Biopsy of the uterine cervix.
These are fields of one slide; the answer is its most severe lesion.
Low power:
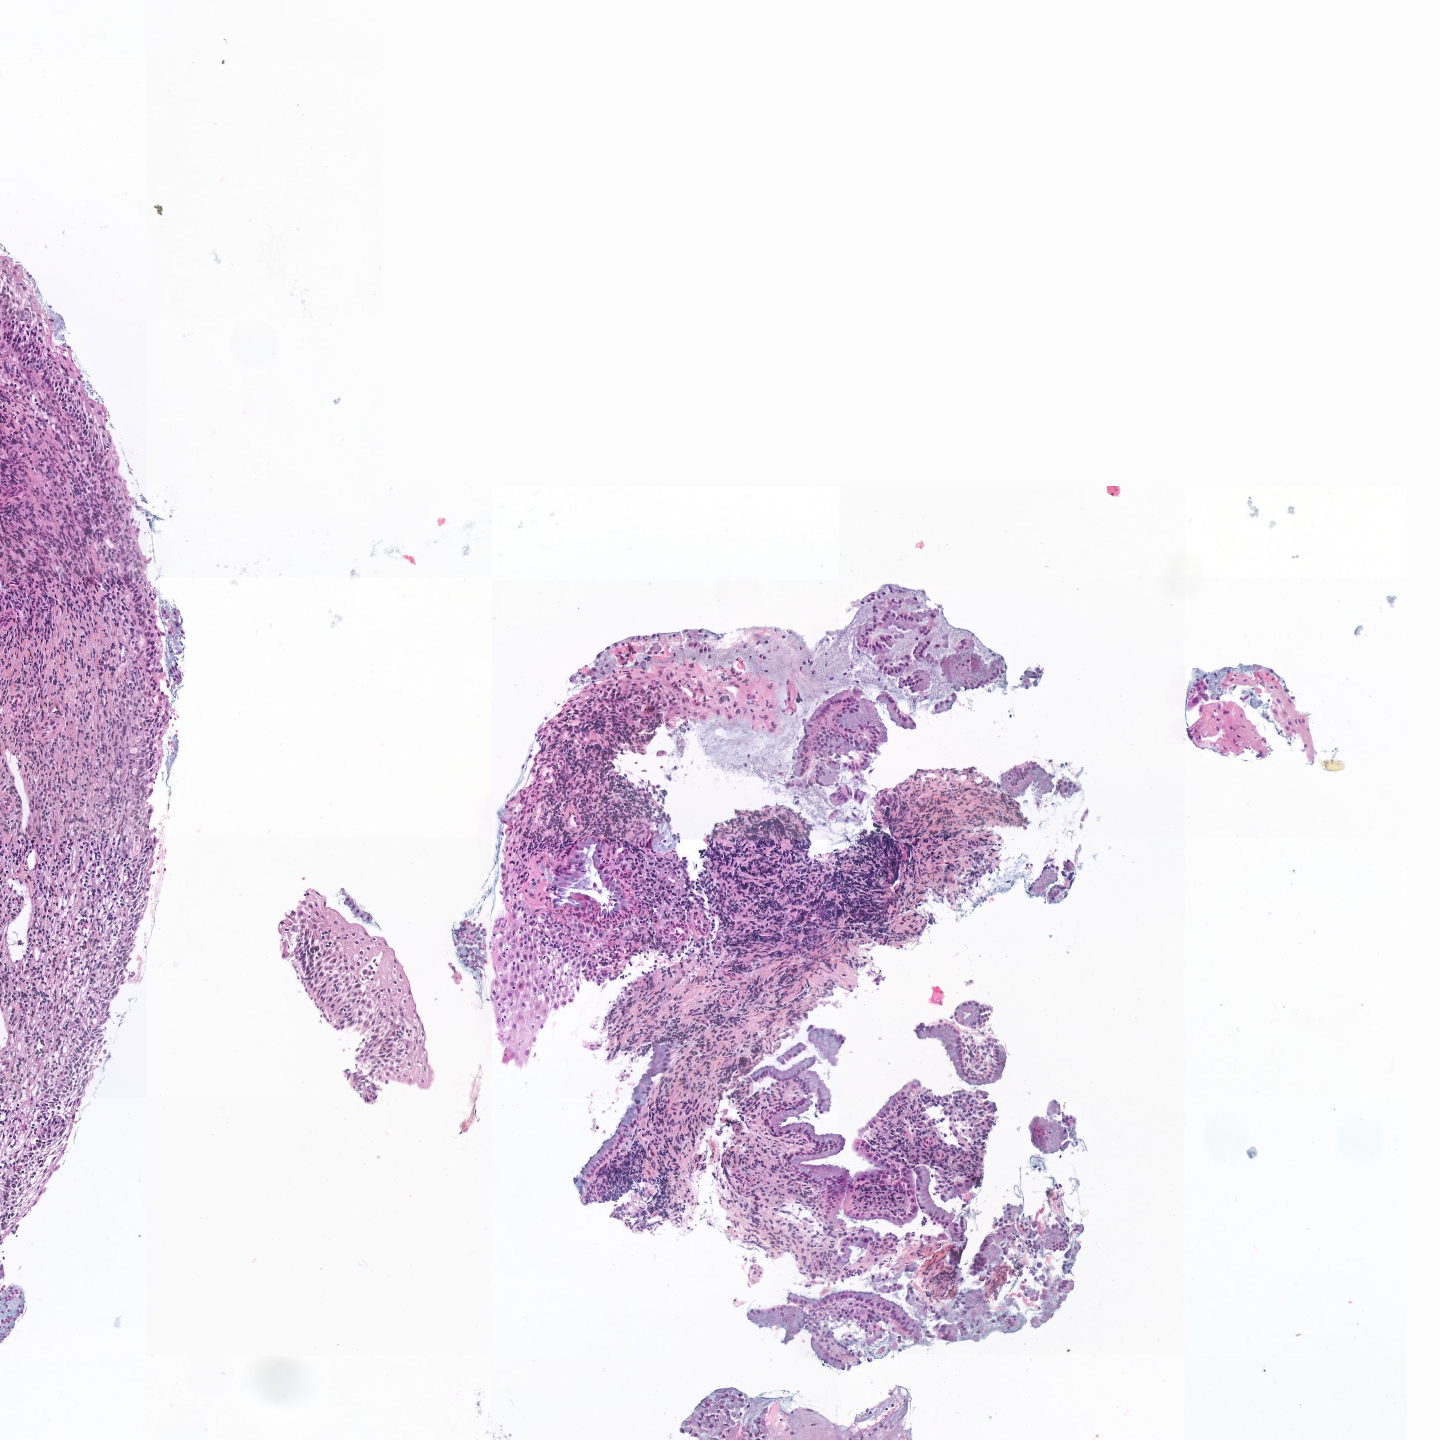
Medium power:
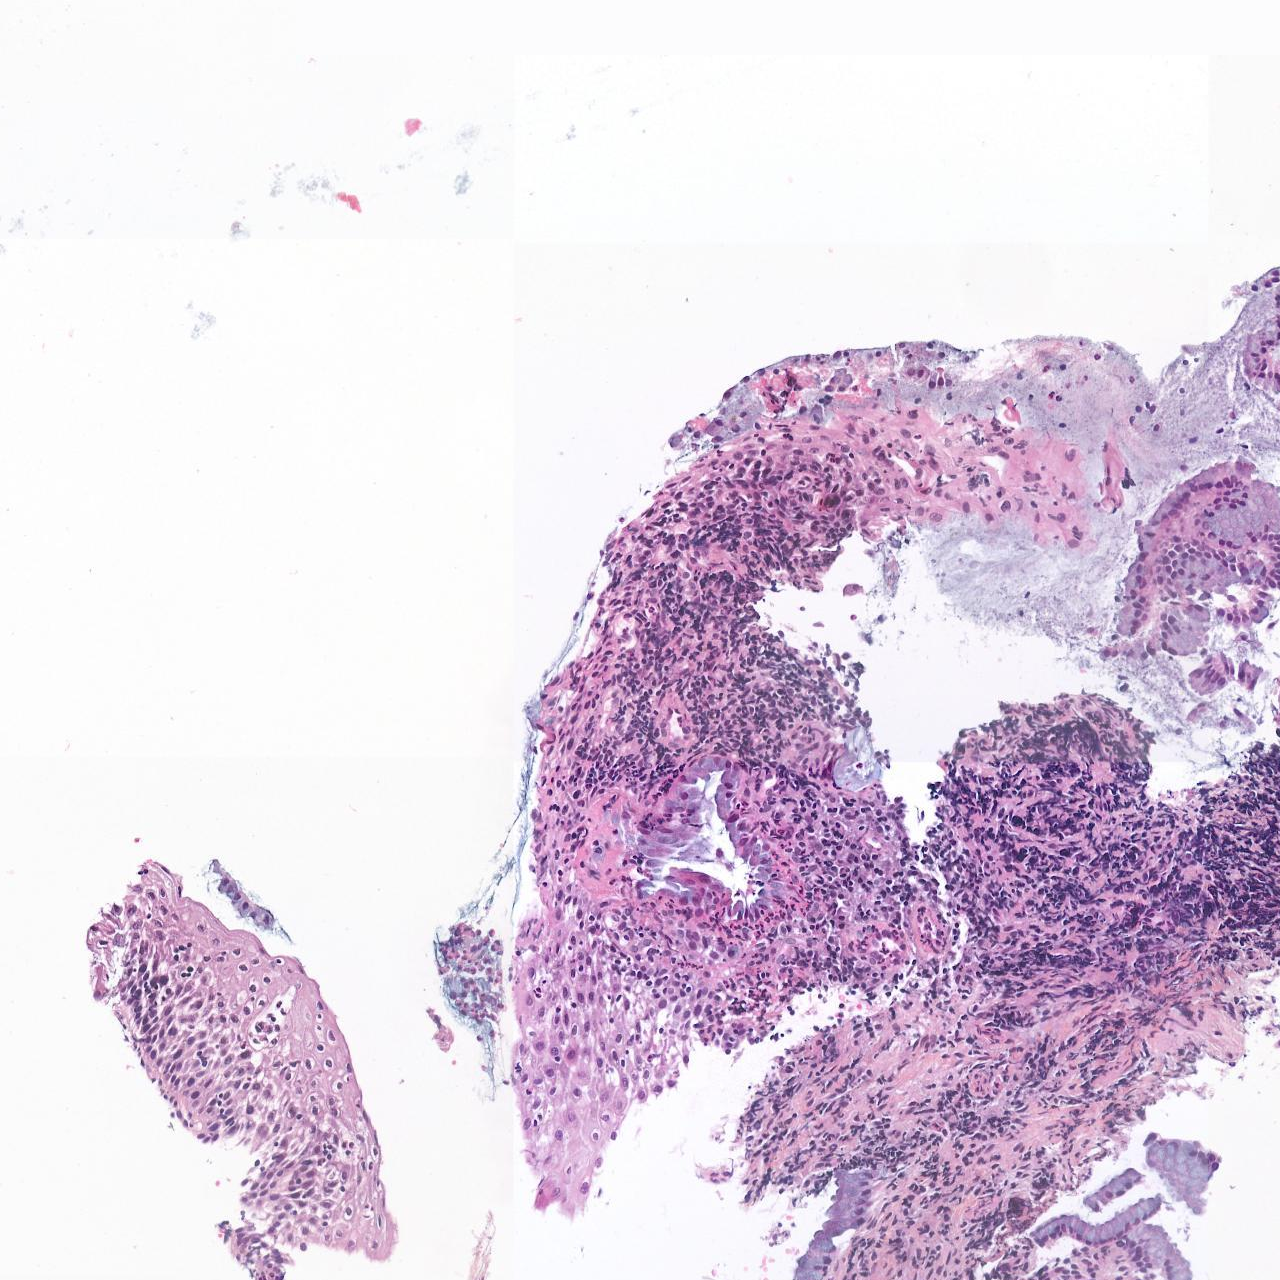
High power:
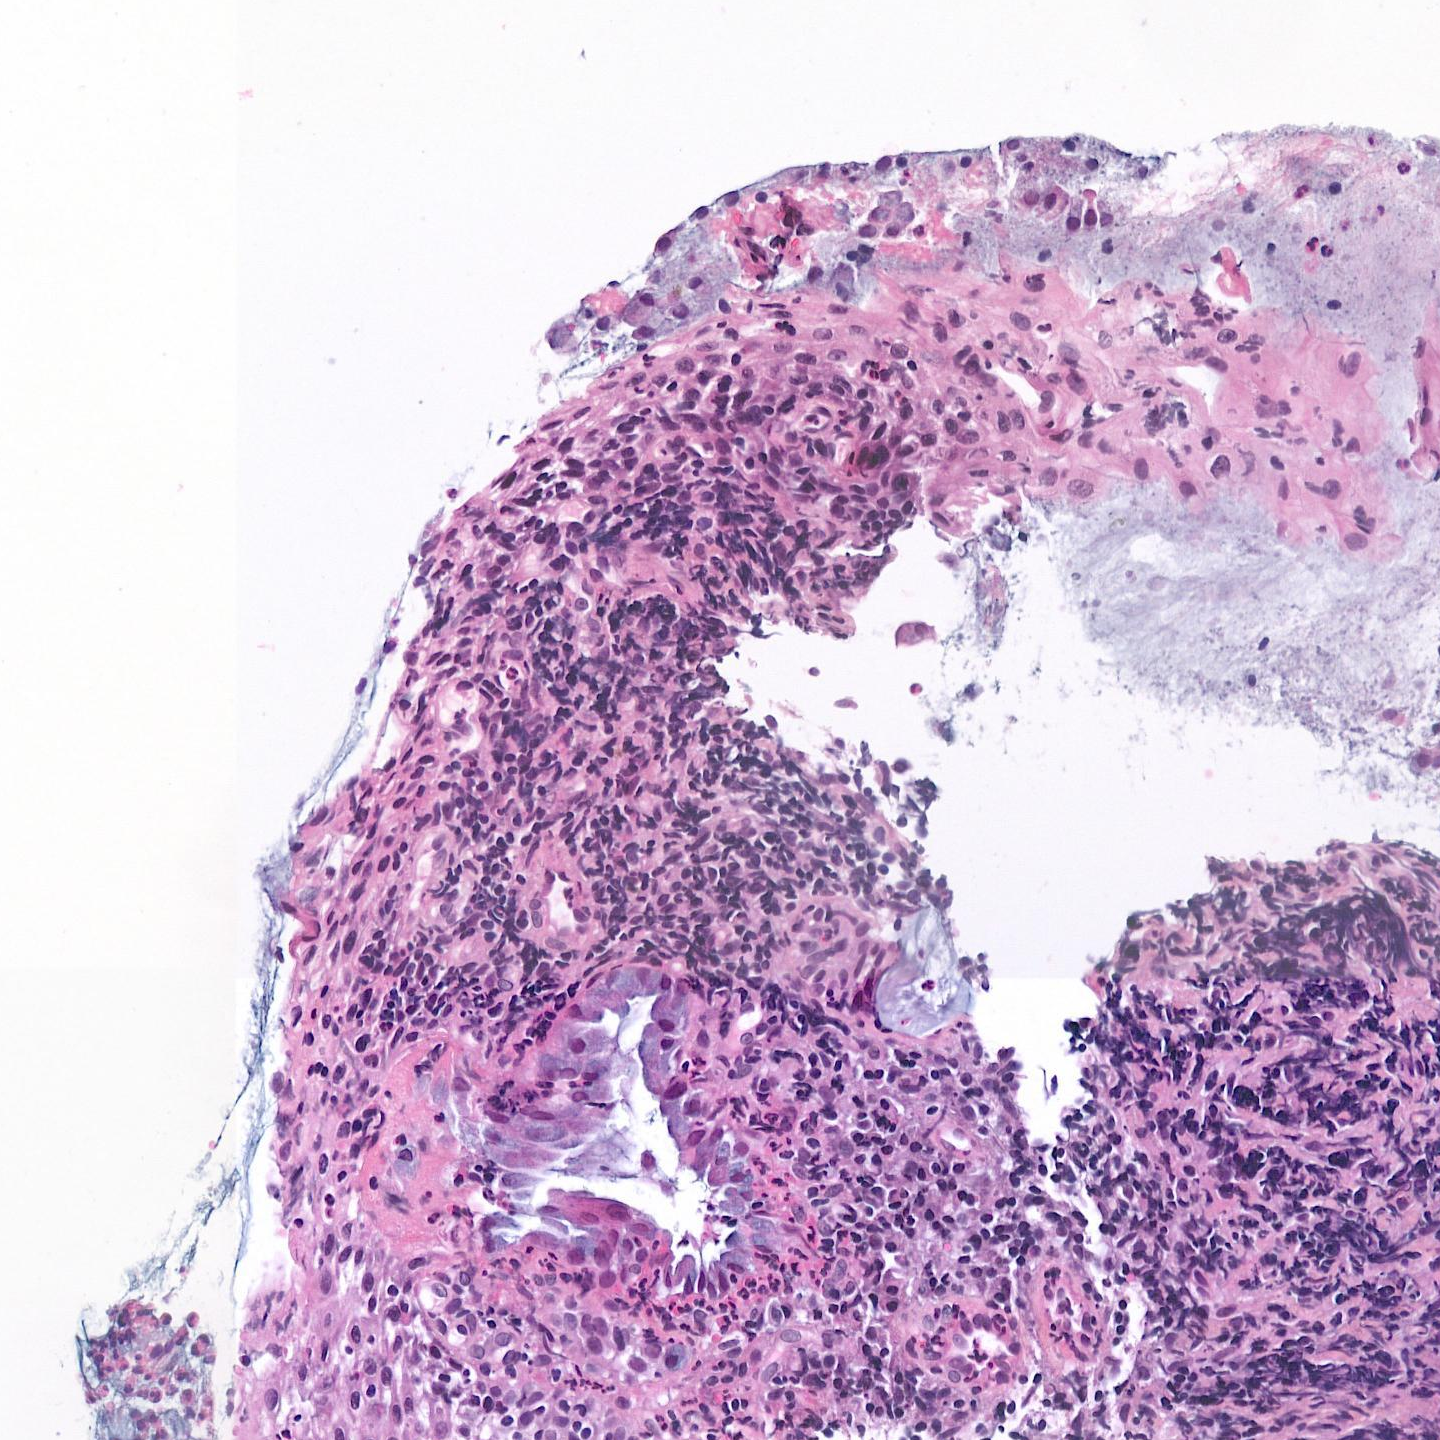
Slide grade: high-grade squamous intraepithelial lesion.